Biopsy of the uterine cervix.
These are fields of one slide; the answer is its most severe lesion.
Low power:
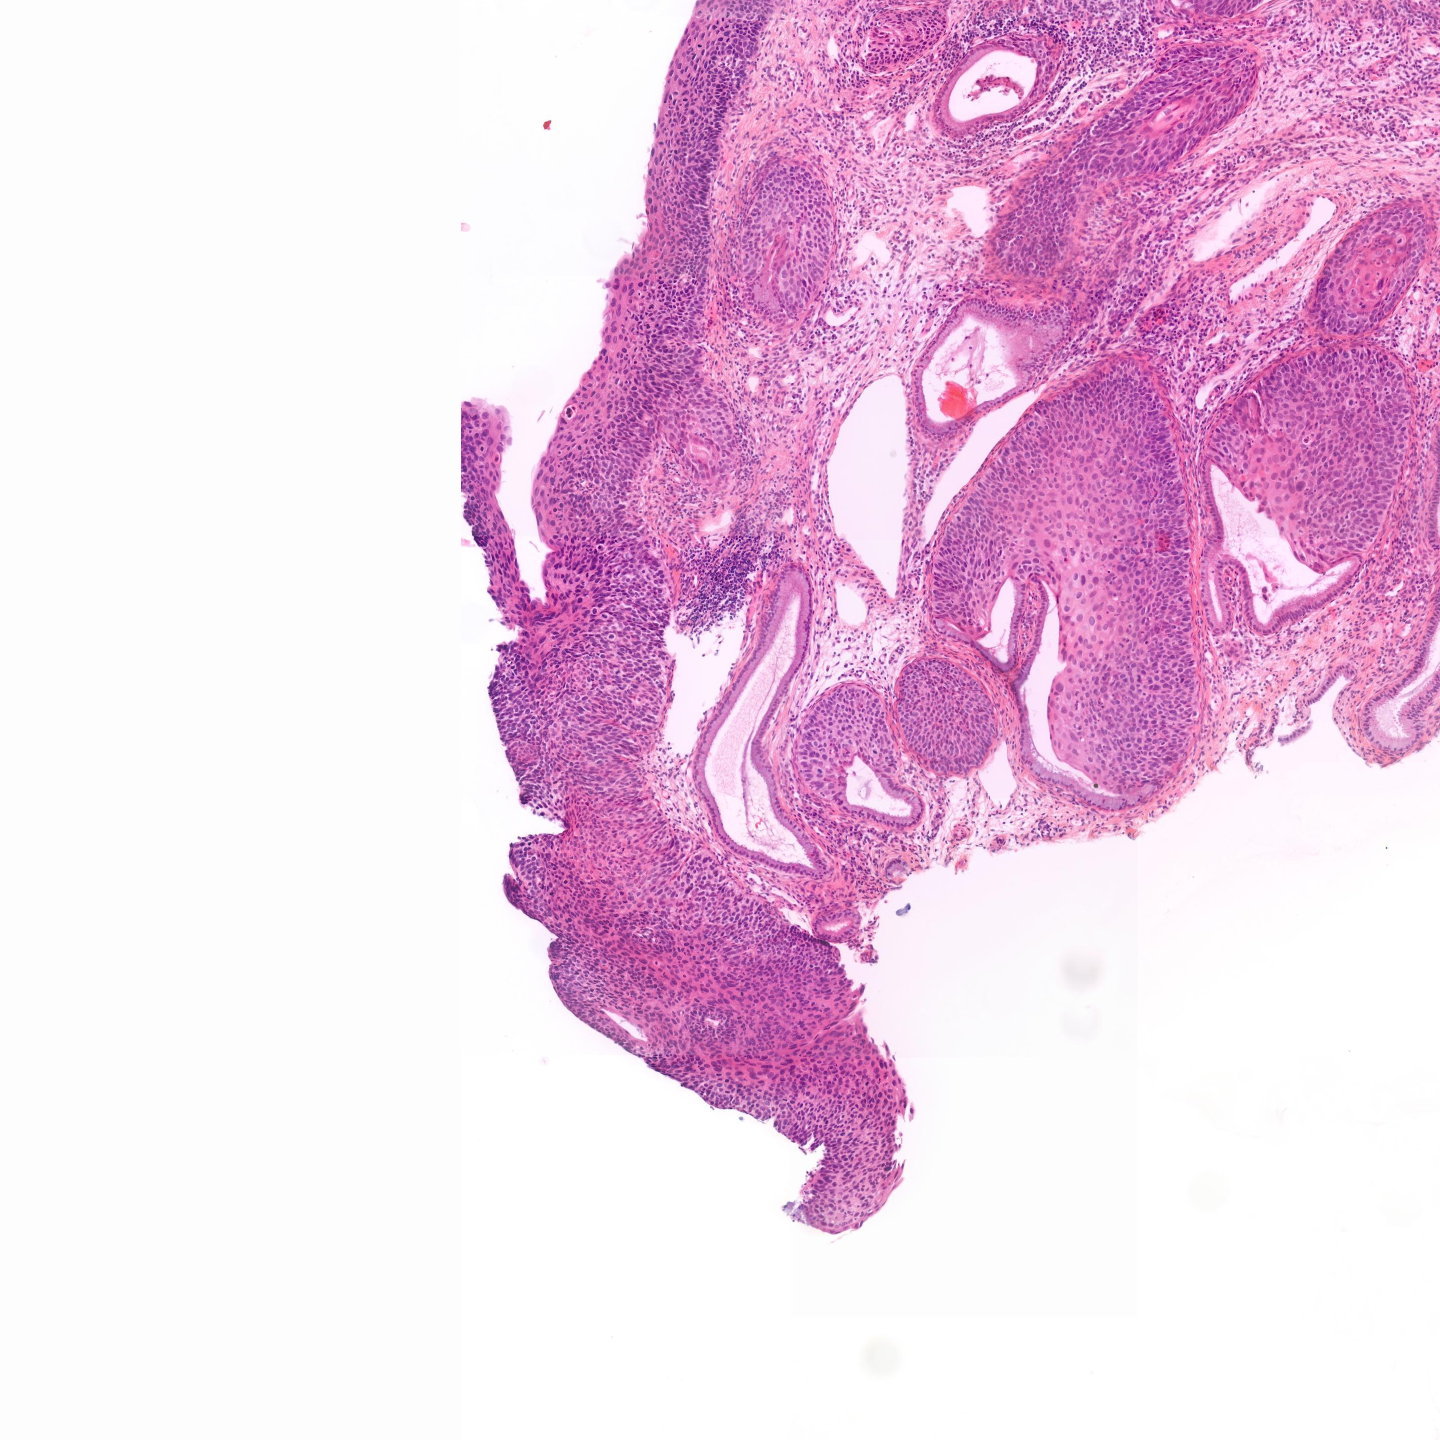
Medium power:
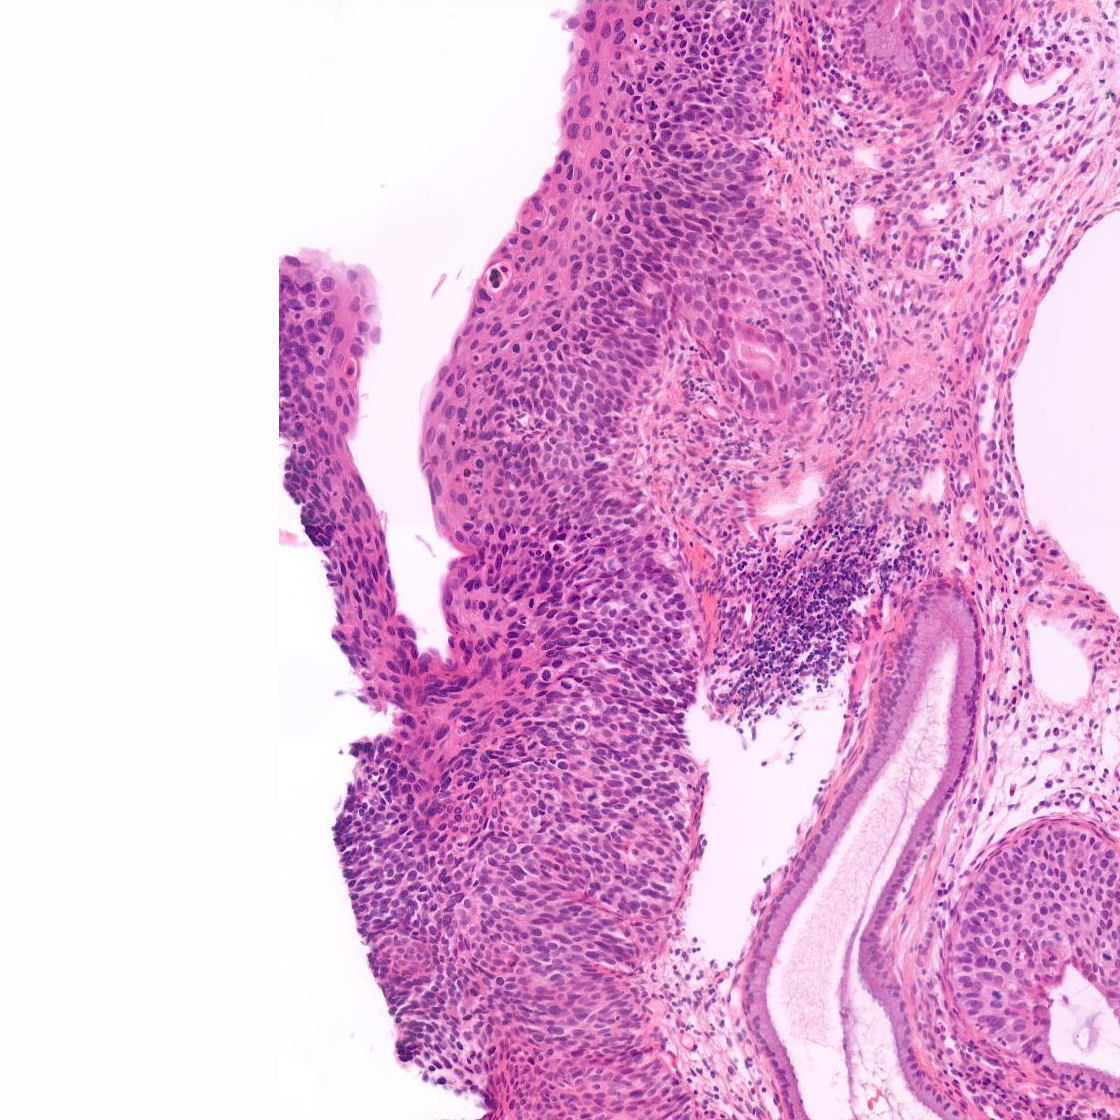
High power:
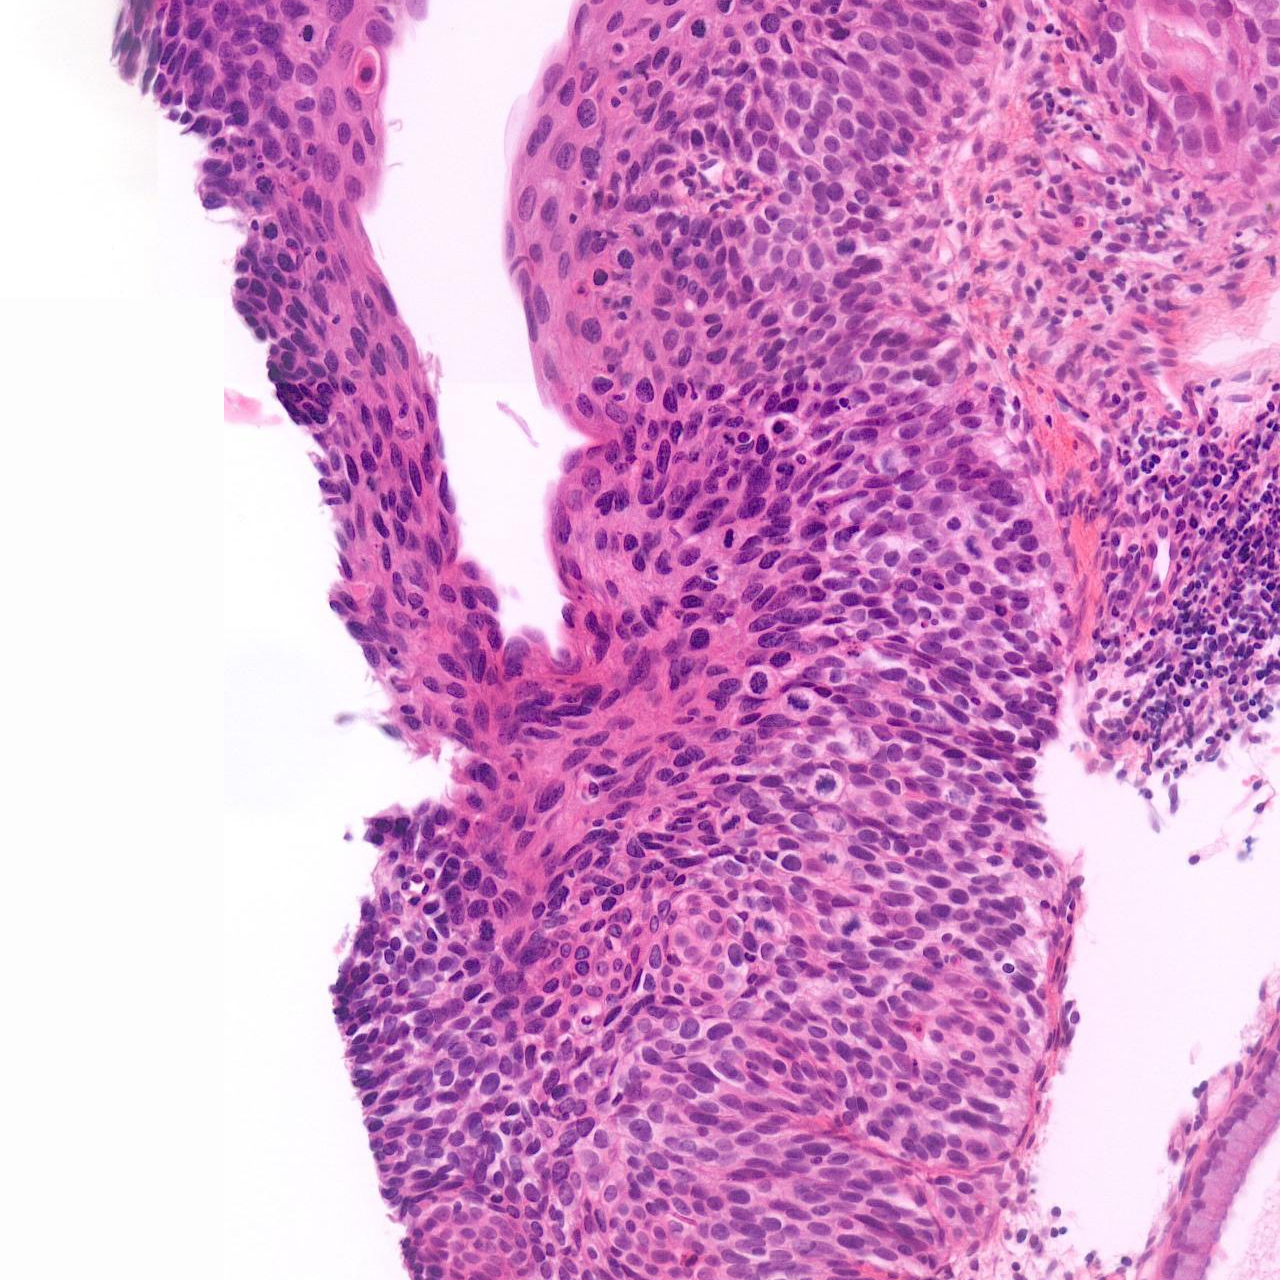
Most severe finding on the slide: HSIL (high-grade squamous intraepithelial lesion).